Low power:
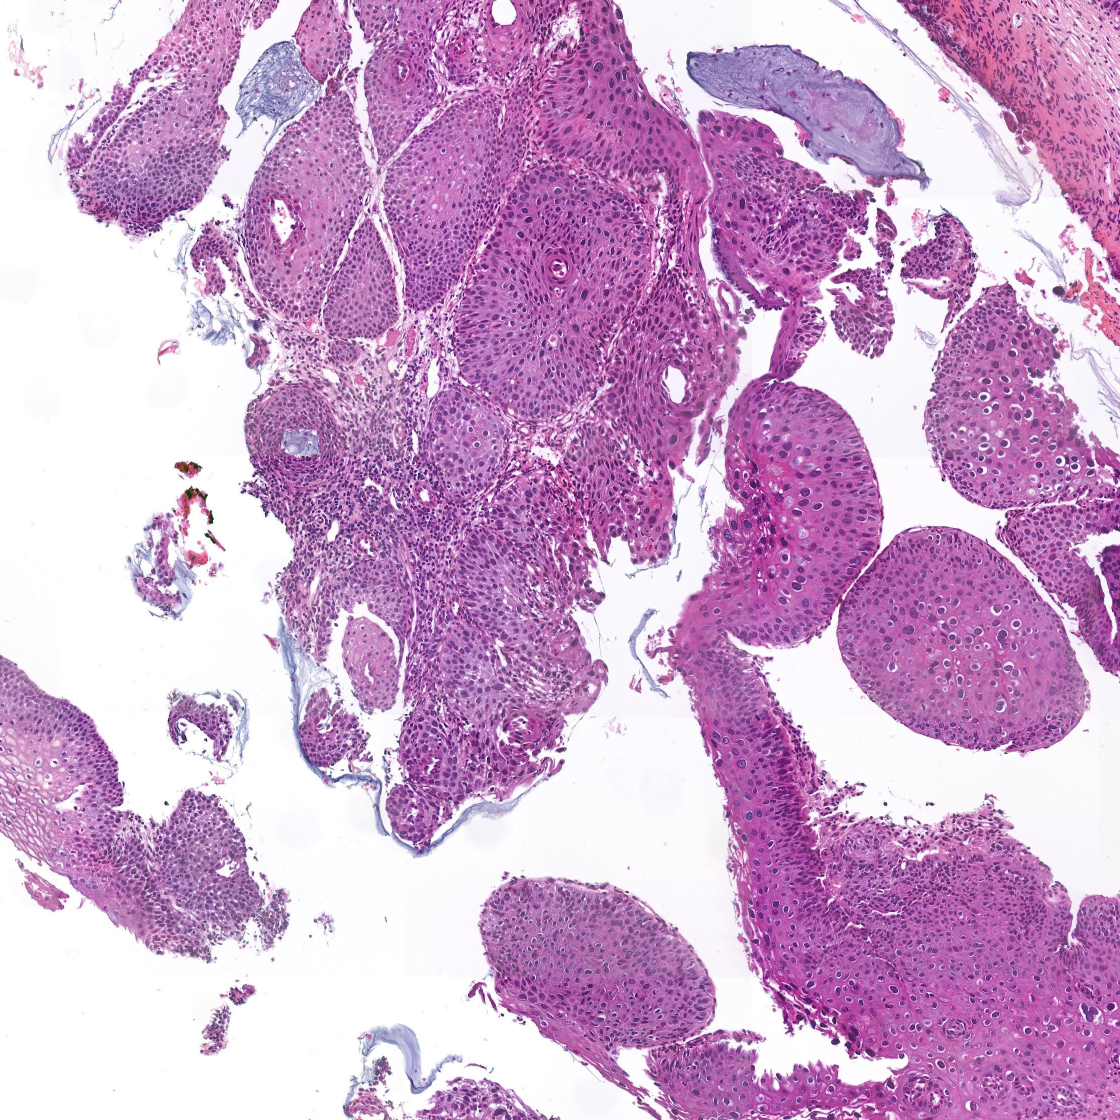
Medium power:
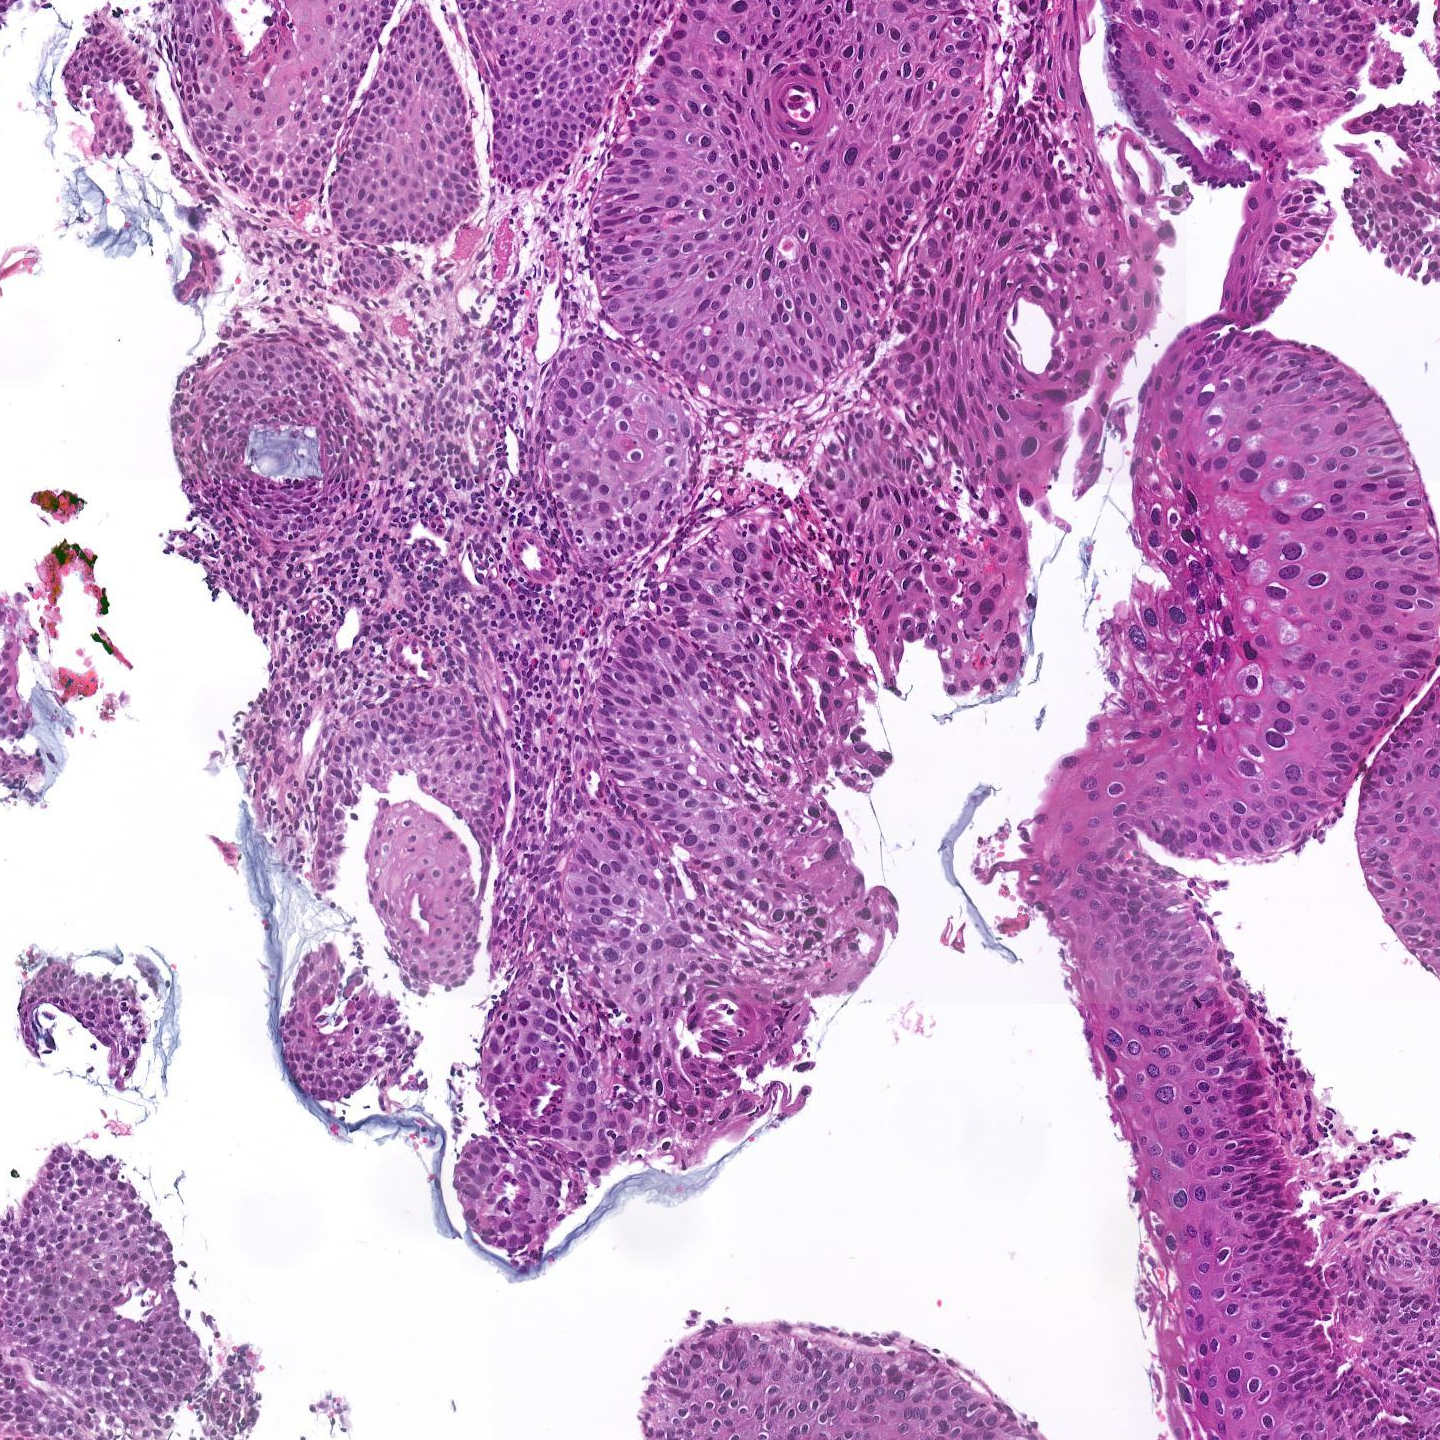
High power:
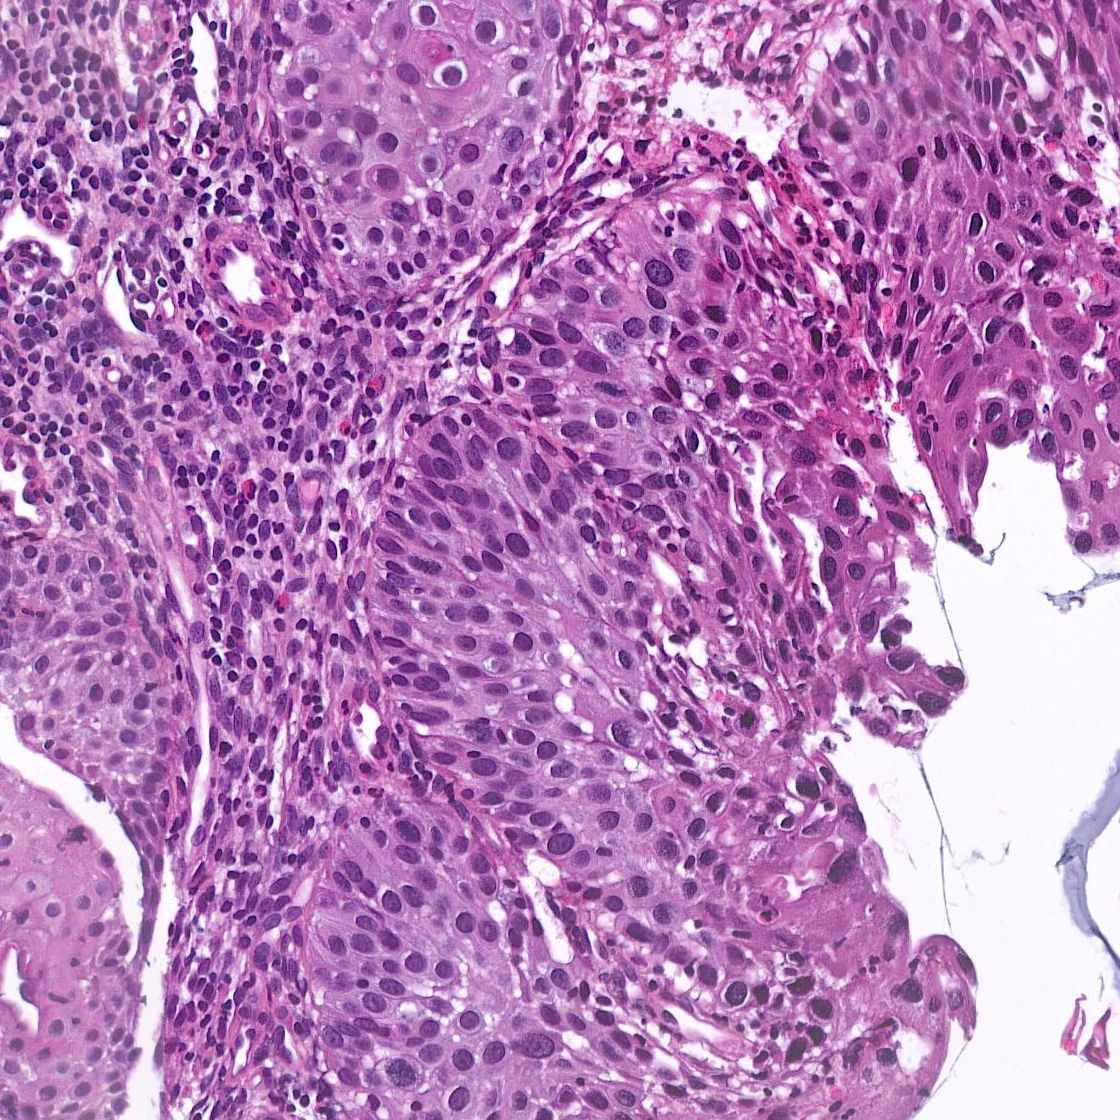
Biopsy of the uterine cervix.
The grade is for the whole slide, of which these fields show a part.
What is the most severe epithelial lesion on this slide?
High-grade squamous intraepithelial lesion.